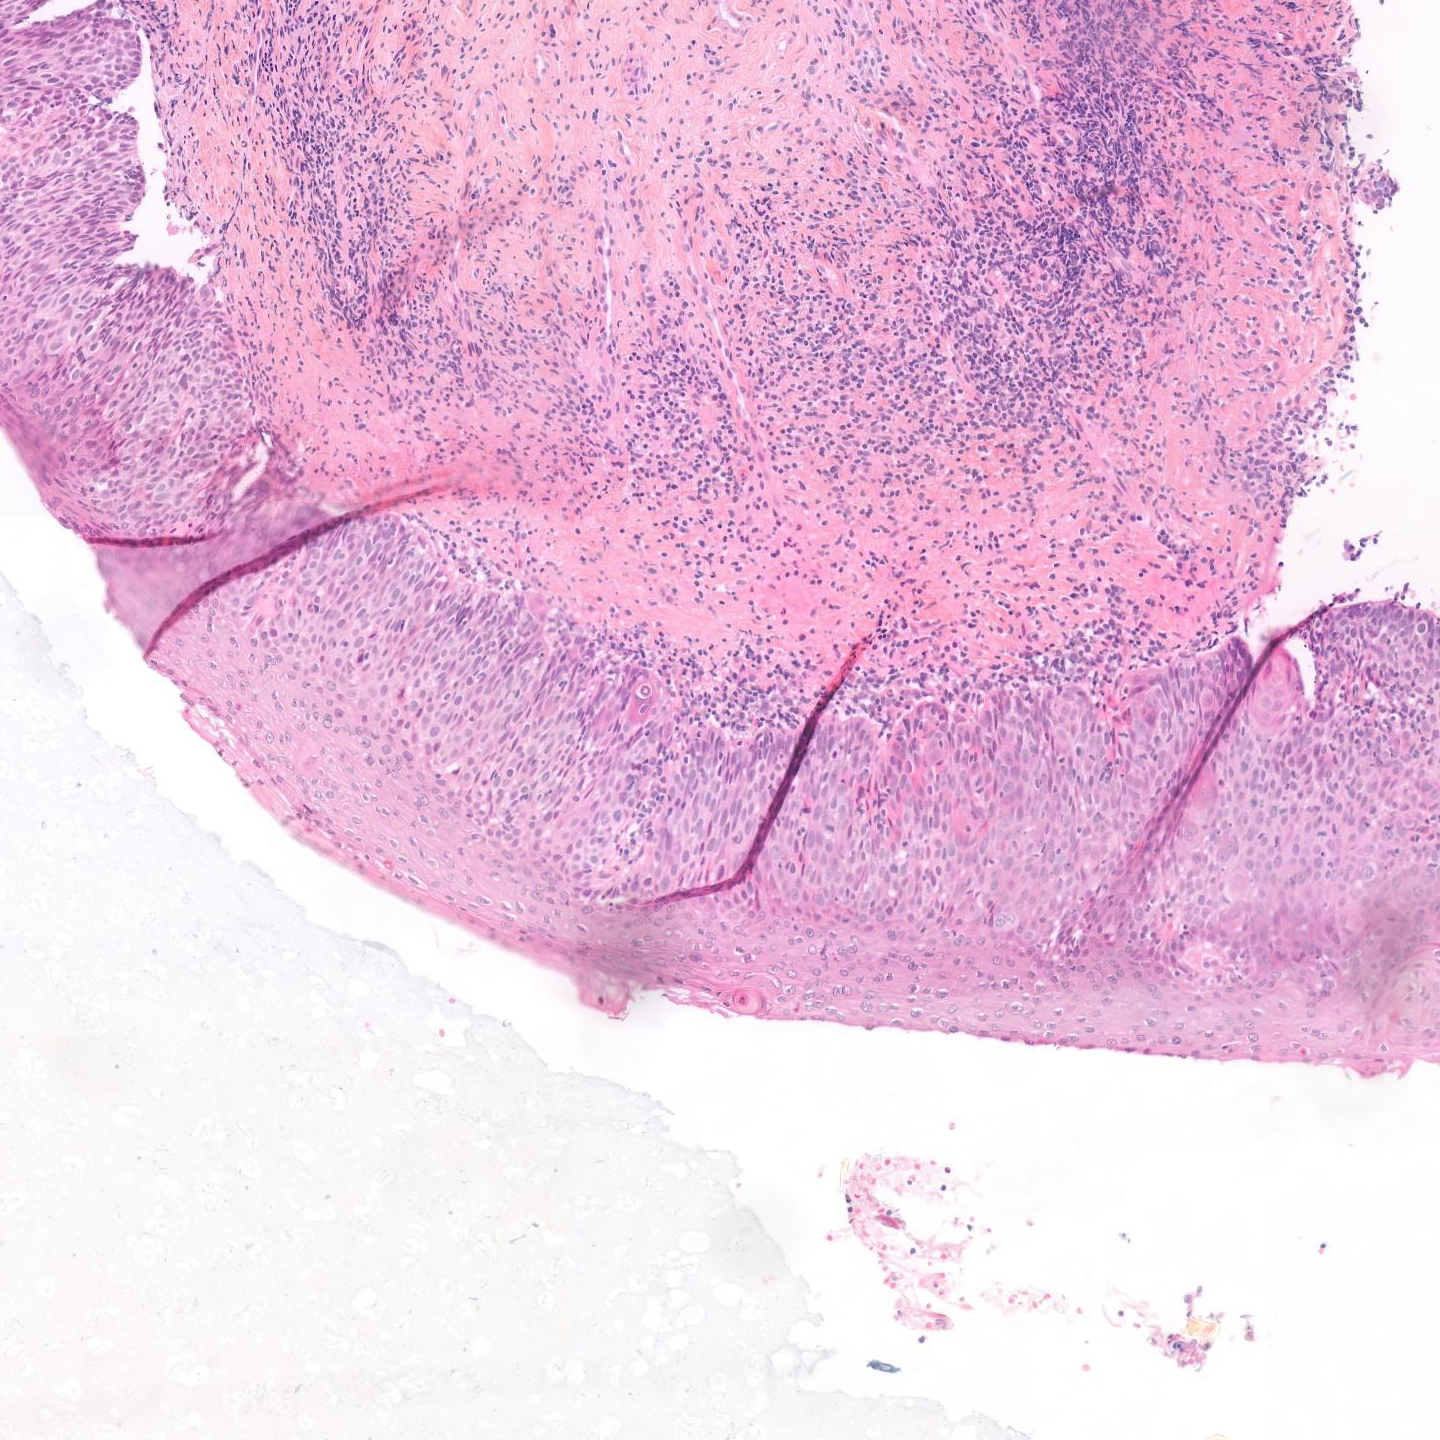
Biopsy of the uterine cervix.
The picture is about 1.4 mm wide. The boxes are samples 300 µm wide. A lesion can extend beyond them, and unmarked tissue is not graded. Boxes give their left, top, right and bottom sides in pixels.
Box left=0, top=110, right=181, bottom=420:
HSIL (high-grade squamous intraepithelial lesion).
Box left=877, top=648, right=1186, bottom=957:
HSIL (high-grade squamous intraepithelial lesion).
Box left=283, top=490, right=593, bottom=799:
HSIL (high-grade squamous intraepithelial lesion).